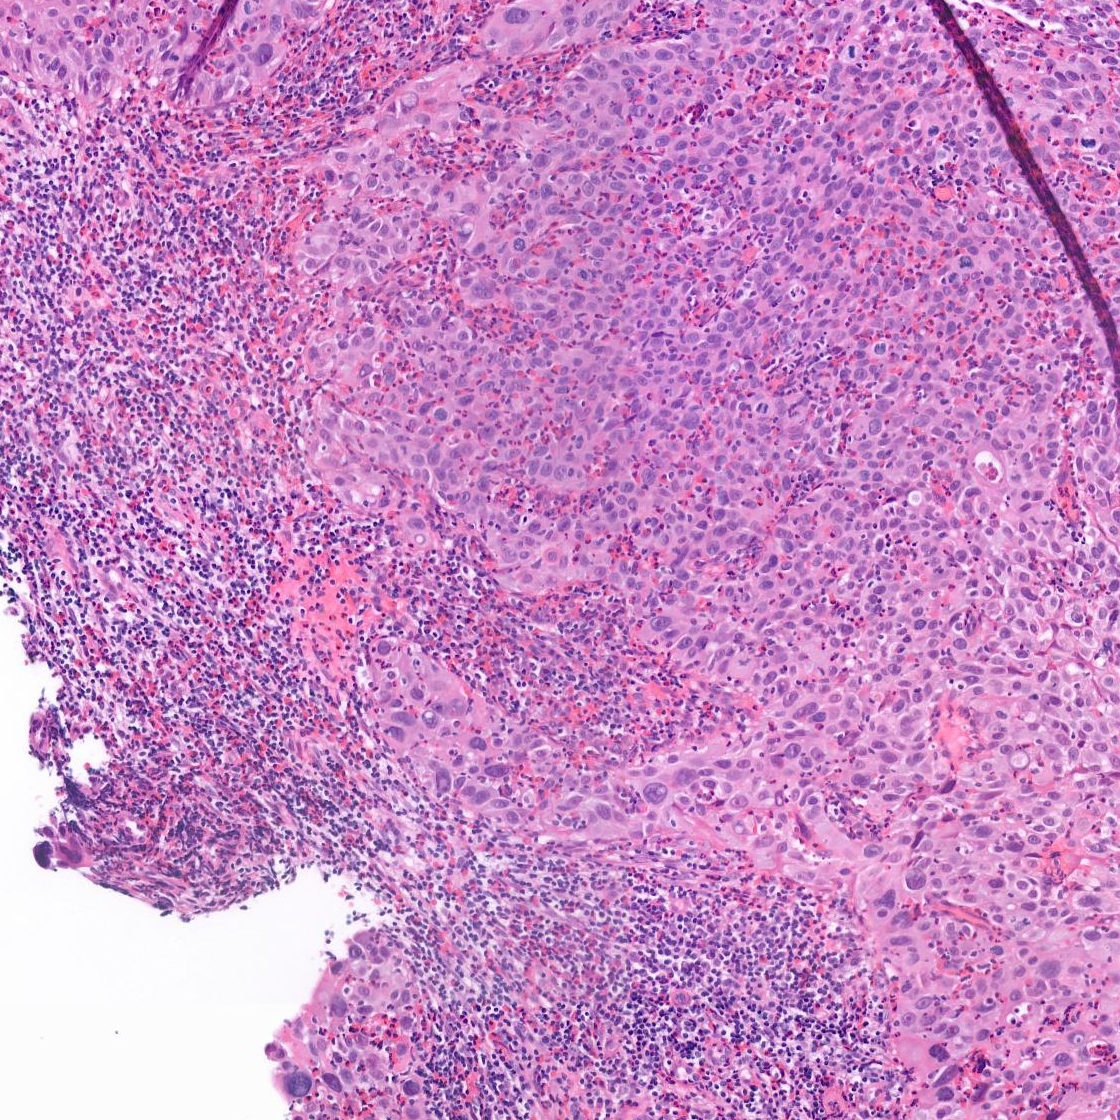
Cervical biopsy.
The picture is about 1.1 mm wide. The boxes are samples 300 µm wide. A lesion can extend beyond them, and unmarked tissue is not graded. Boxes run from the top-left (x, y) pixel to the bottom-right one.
Invasive cancer (squamous carcinoma): (137, 184) to (446, 494); (337, 420) to (646, 730); (769, 744) to (1078, 1054)